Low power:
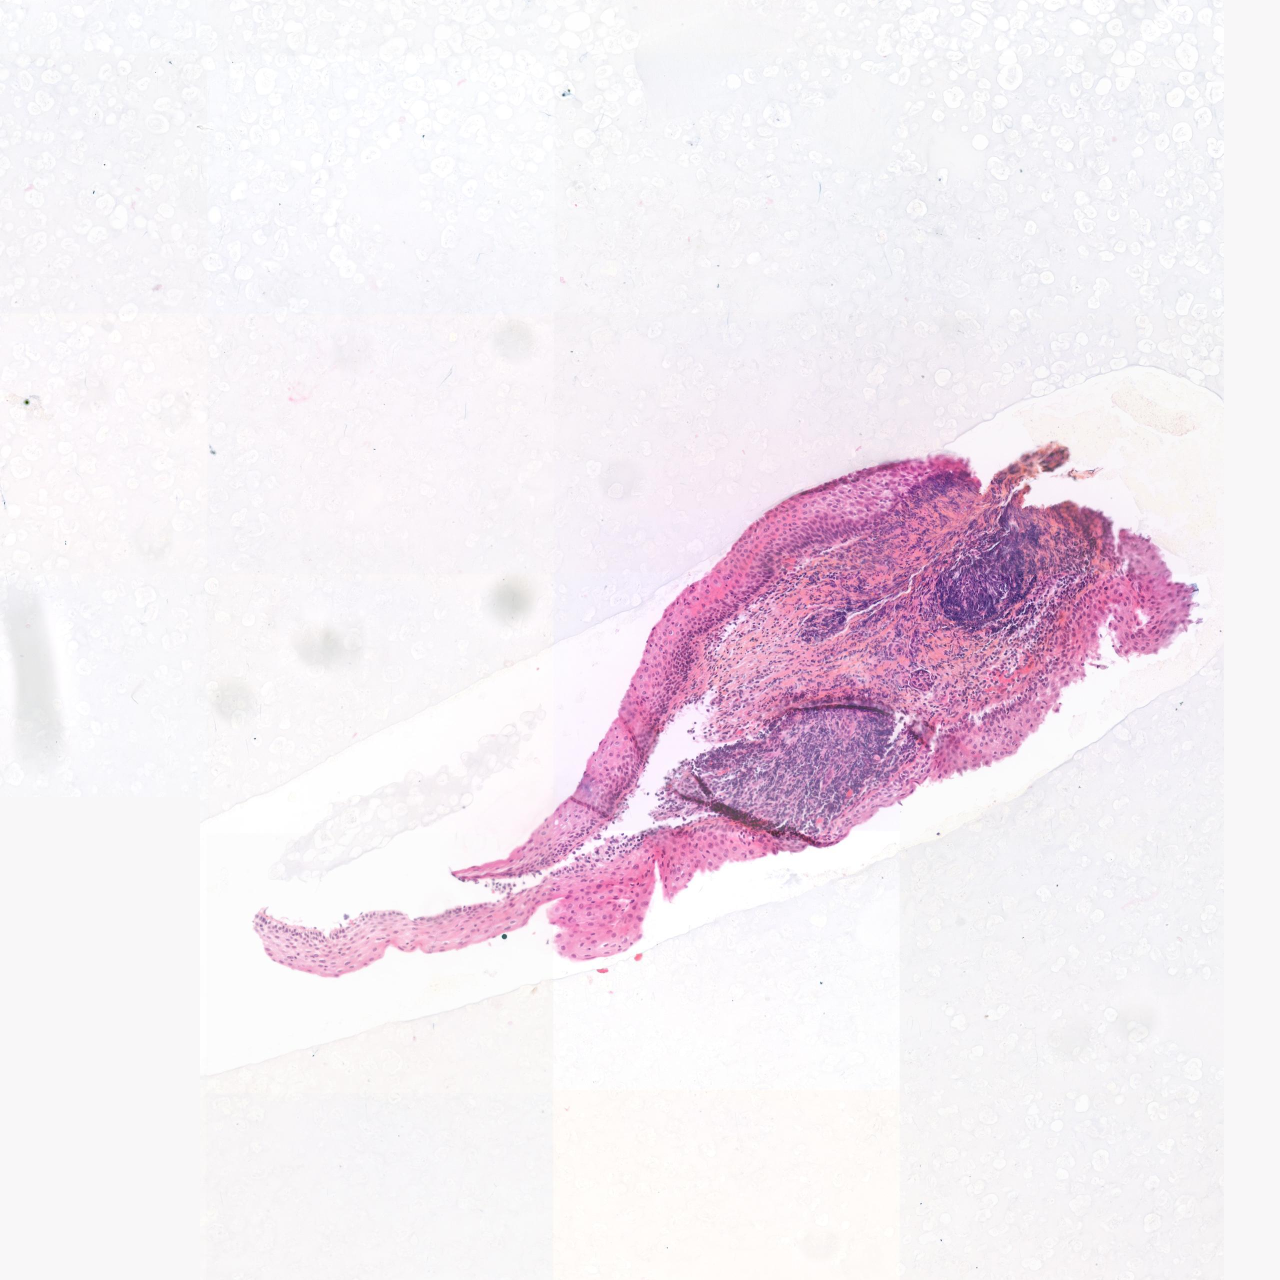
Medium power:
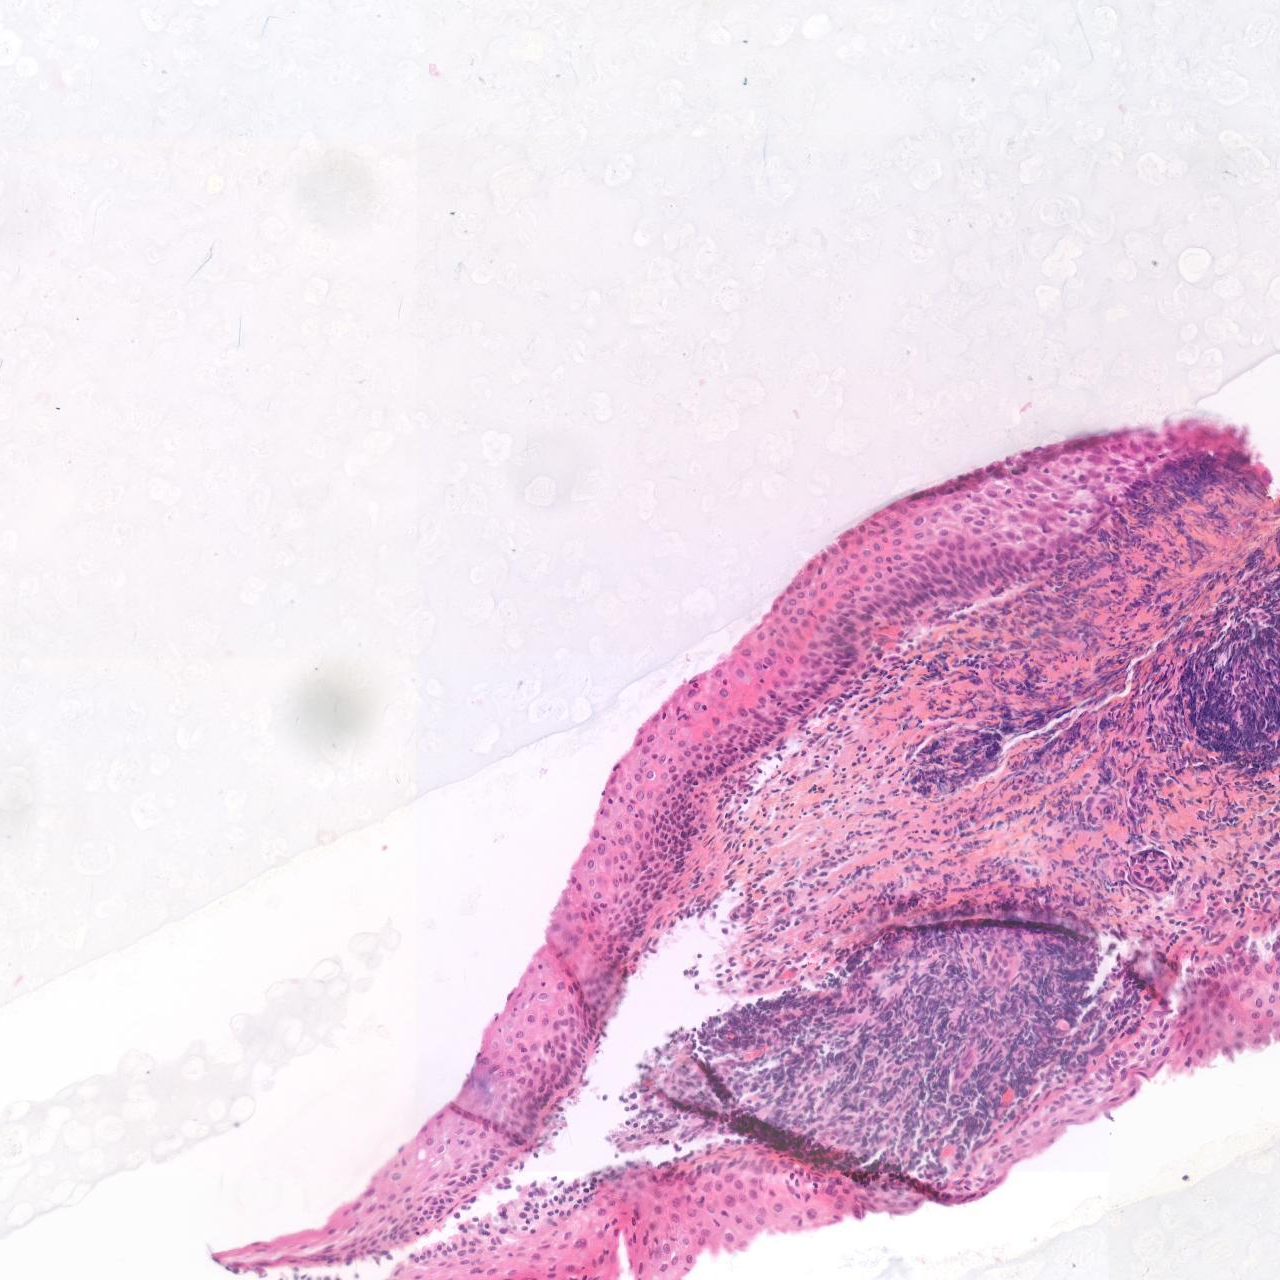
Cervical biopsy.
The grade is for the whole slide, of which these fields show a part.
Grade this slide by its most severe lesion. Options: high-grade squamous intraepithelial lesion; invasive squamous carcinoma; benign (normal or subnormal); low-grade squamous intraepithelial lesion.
Benign (normal or subnormal).